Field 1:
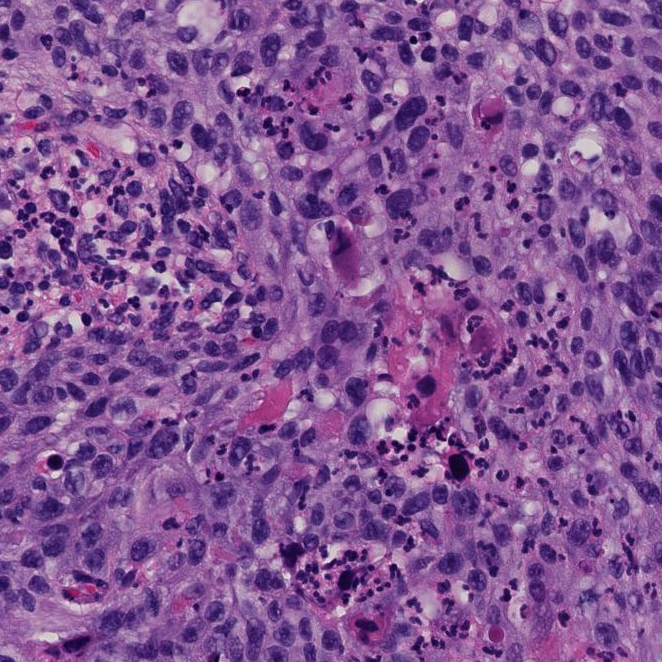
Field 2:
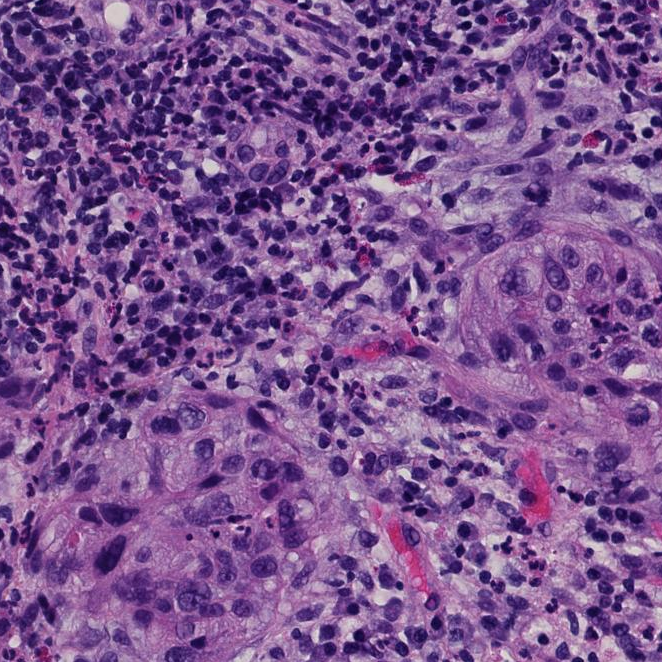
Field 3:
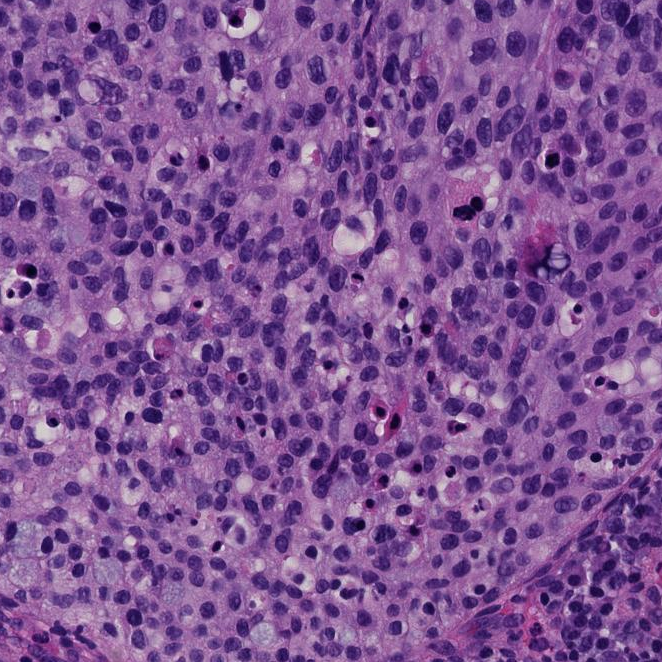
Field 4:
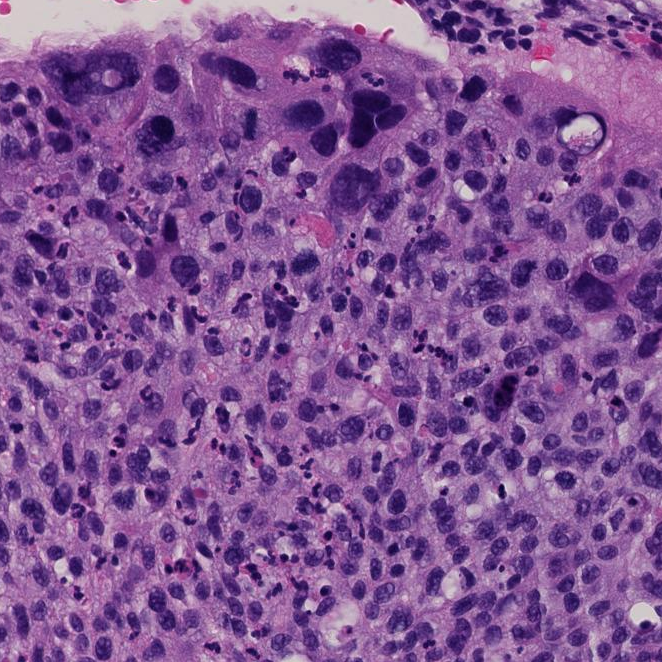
Biopsy of the uterine cervix.
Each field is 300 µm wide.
Field 1: invasive cancer (squamous carcinoma).
Field 2: invasive cancer (squamous carcinoma).
Field 3: invasive cancer (squamous carcinoma).
Field 4: invasive cancer (squamous carcinoma).